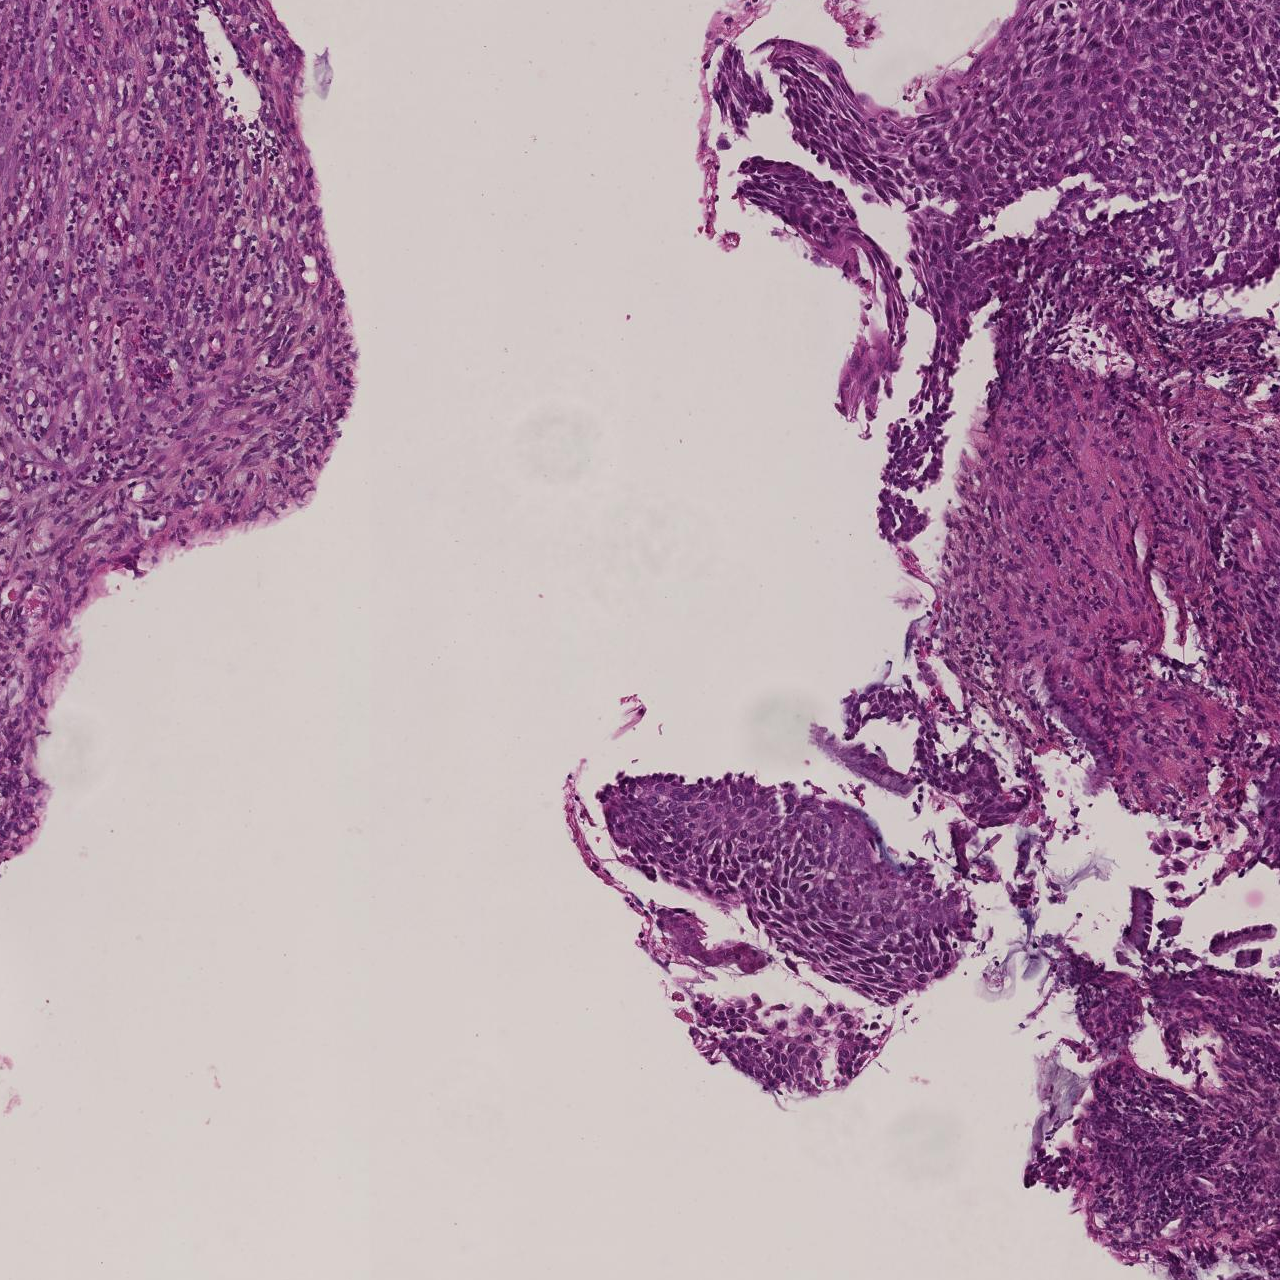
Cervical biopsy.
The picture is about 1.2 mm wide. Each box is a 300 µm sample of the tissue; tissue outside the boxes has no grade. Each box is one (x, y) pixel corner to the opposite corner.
High-grade squamous intraepithelial lesion: (972, 0) to (1280, 320); (674, 699) to (1005, 1030)